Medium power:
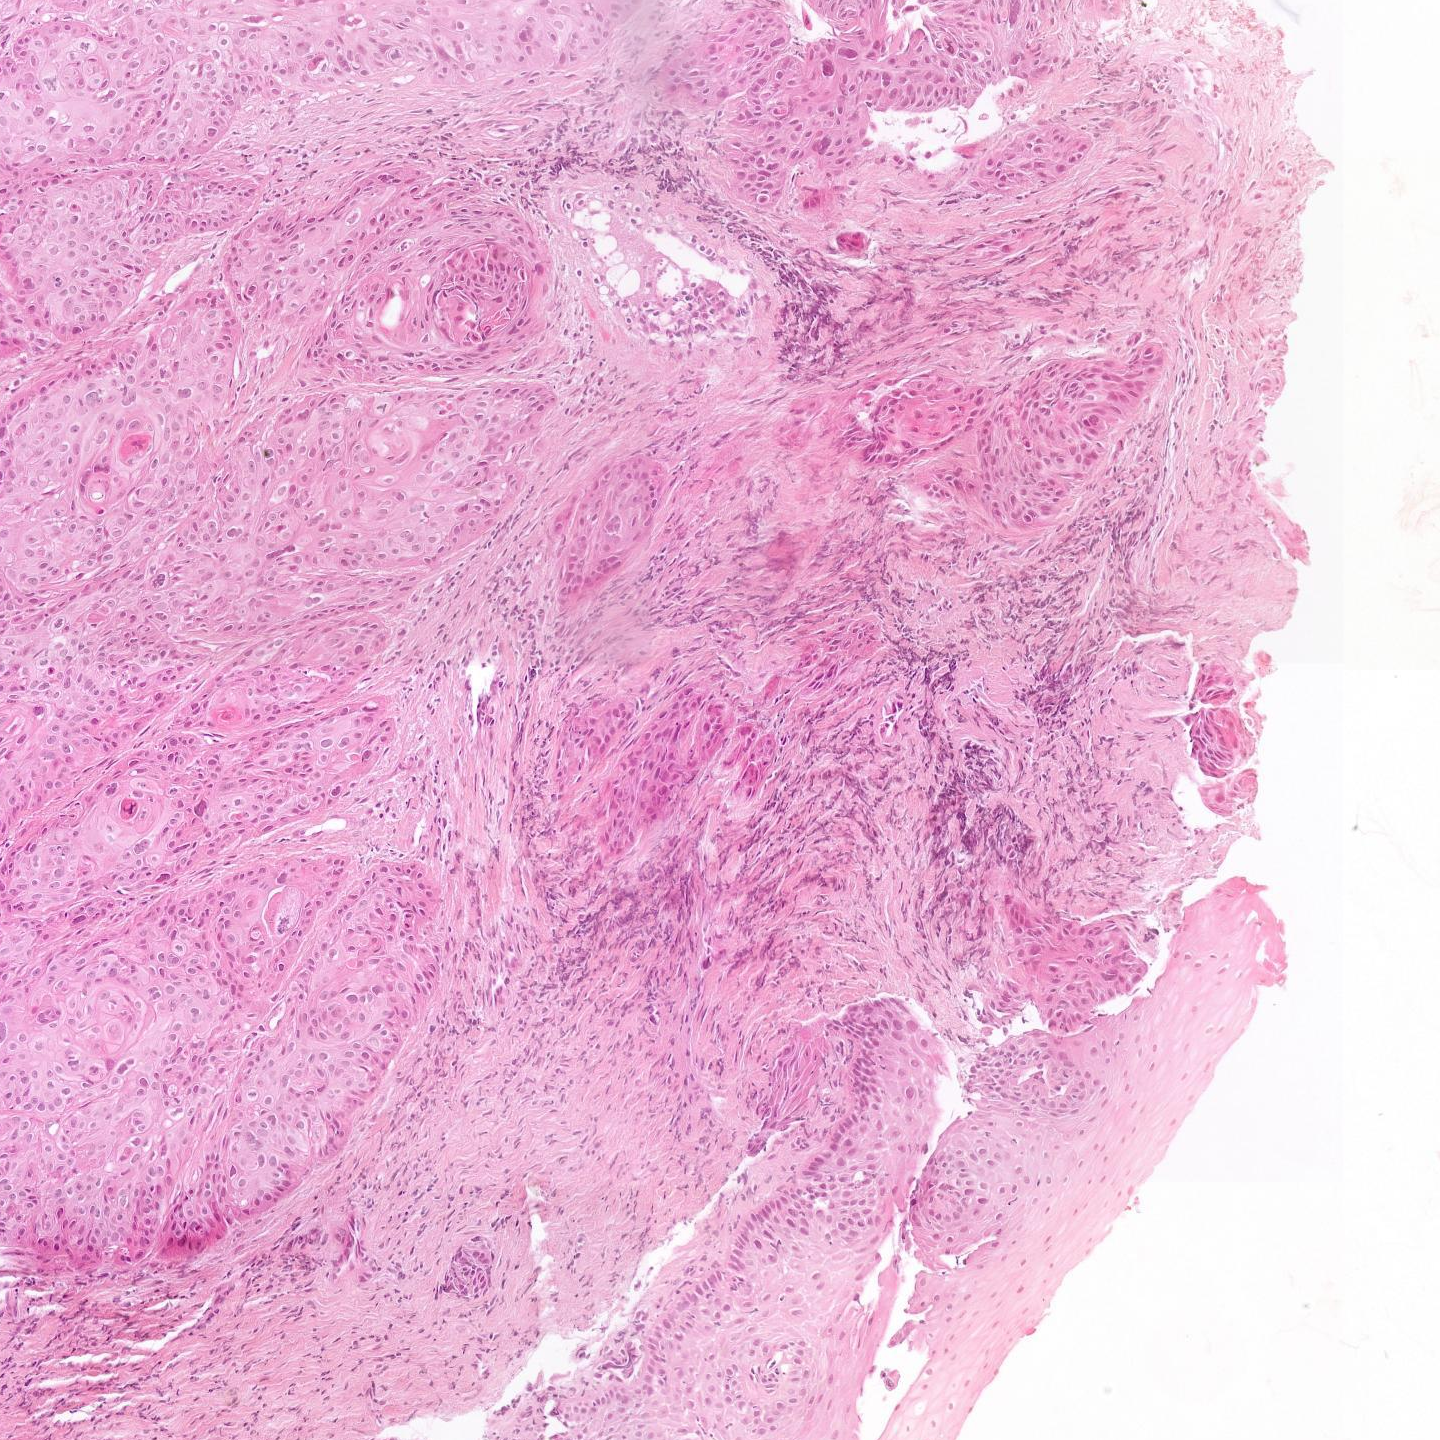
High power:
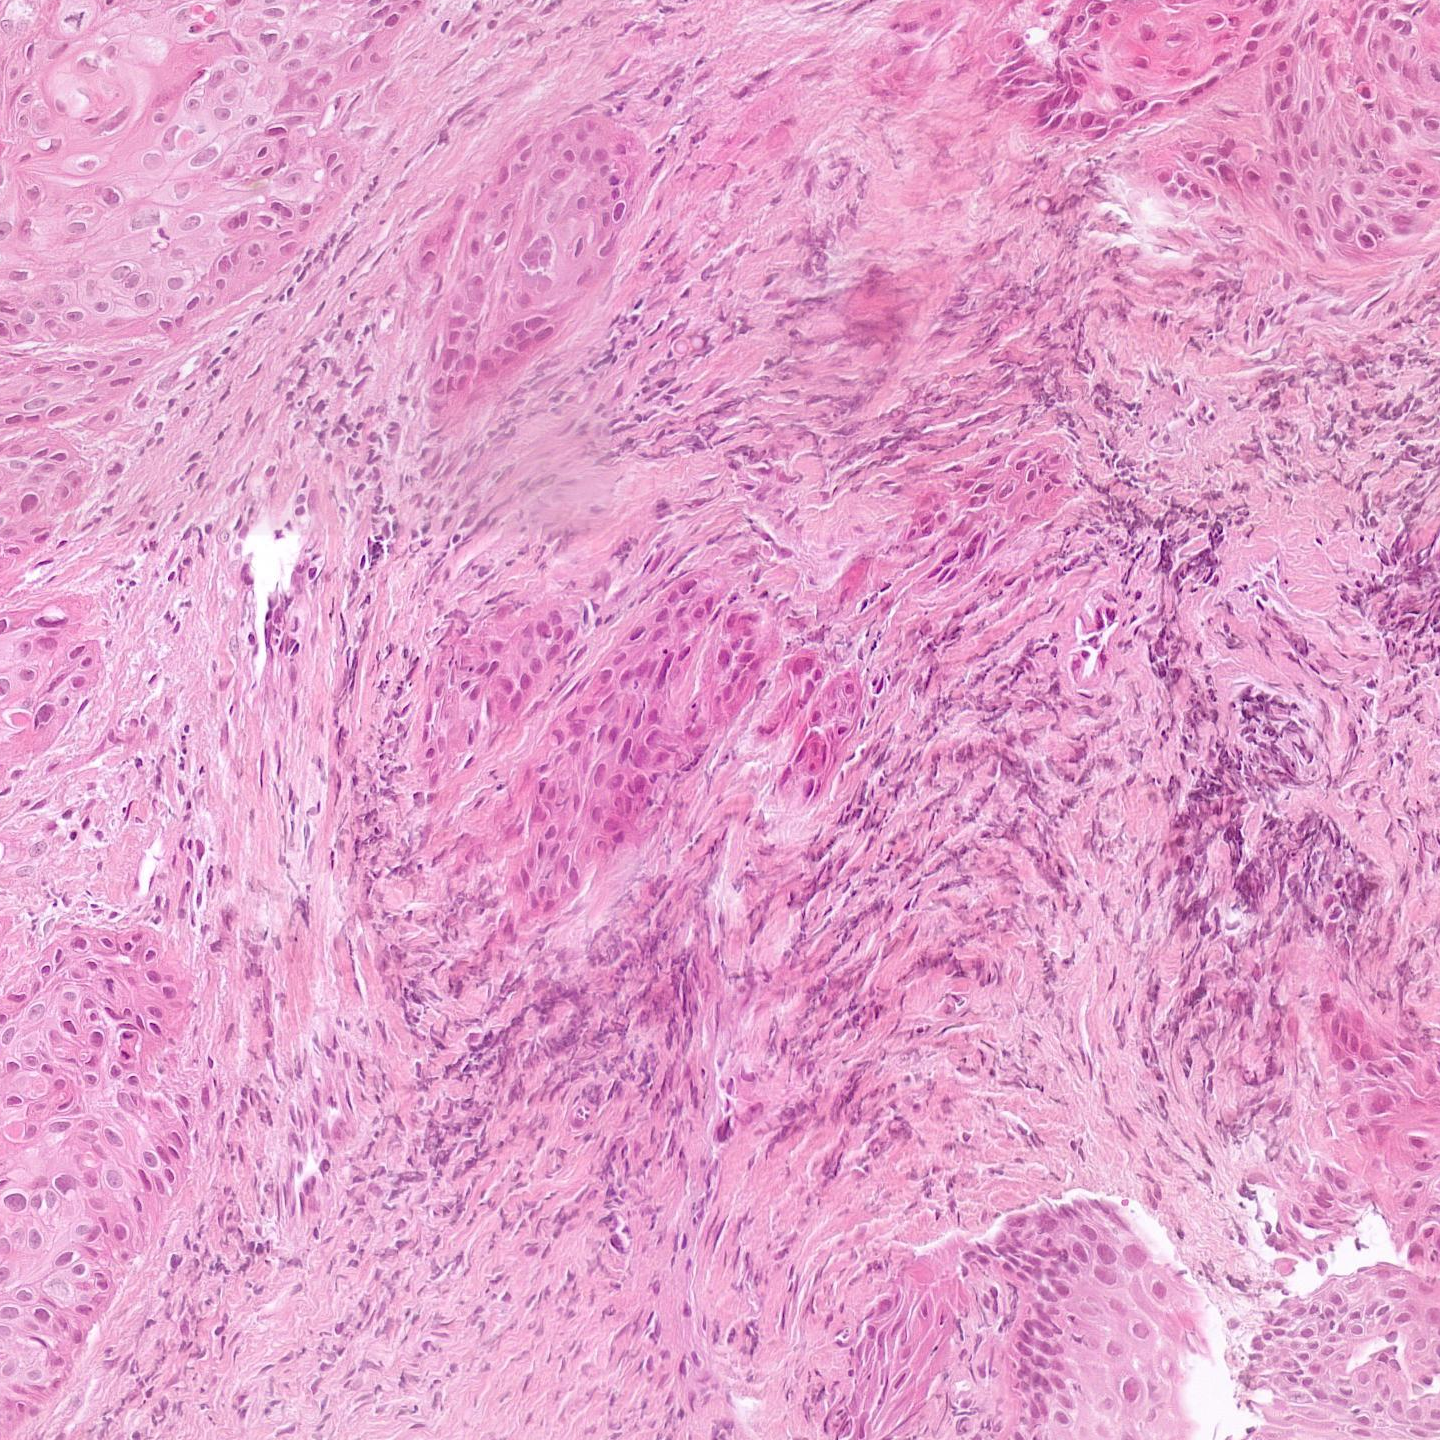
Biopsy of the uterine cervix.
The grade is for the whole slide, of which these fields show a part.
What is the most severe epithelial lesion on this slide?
Most severe finding on the slide: invasive cancer (squamous carcinoma).